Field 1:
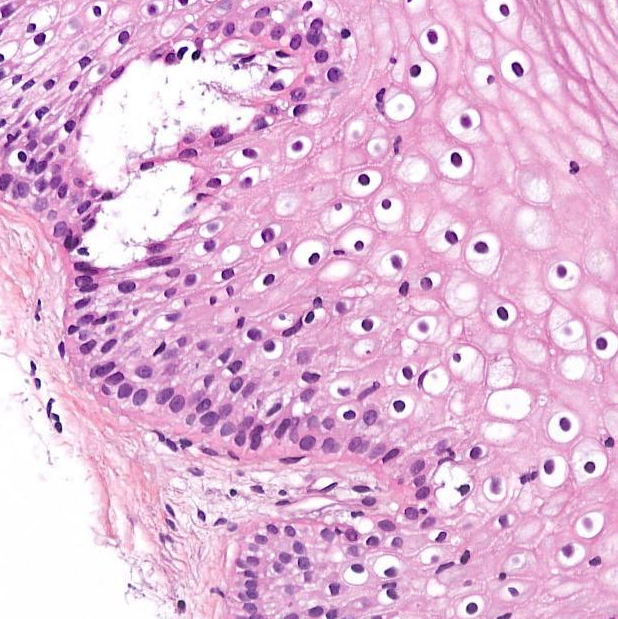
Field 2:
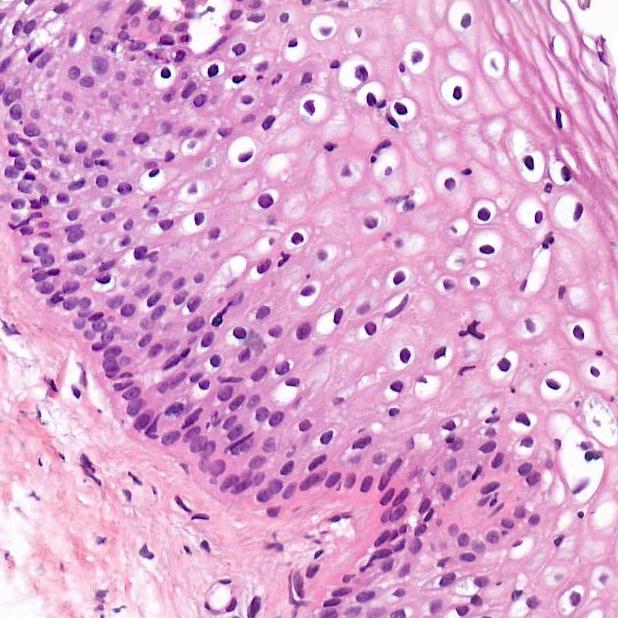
Cervical biopsy.
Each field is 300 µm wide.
Field 1: benign (normal or subnormal).
Field 2: benign (normal or subnormal).